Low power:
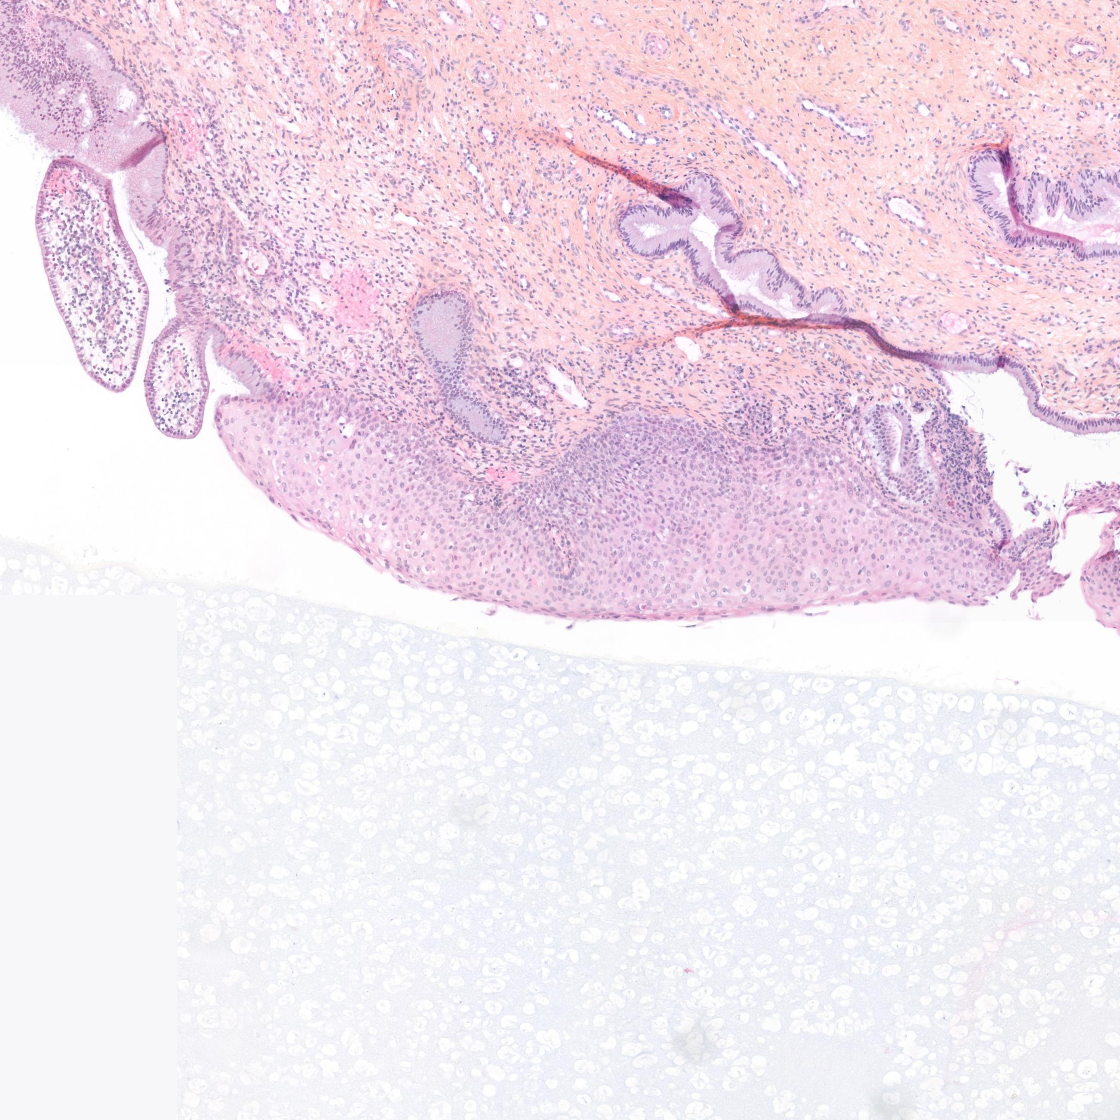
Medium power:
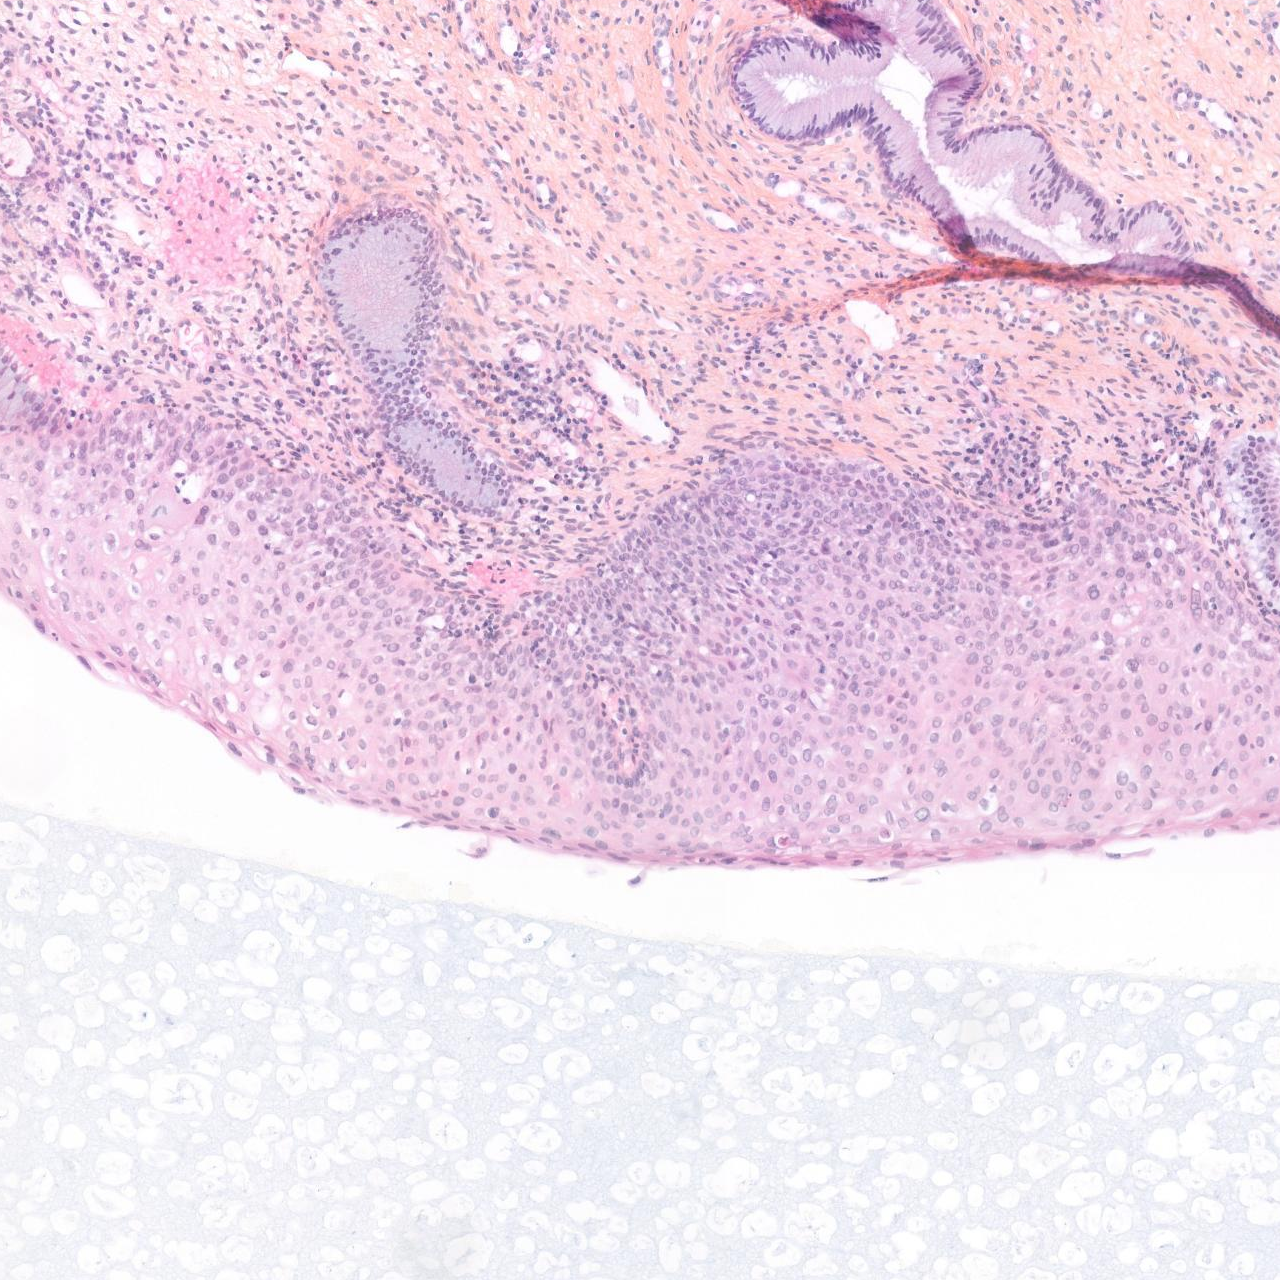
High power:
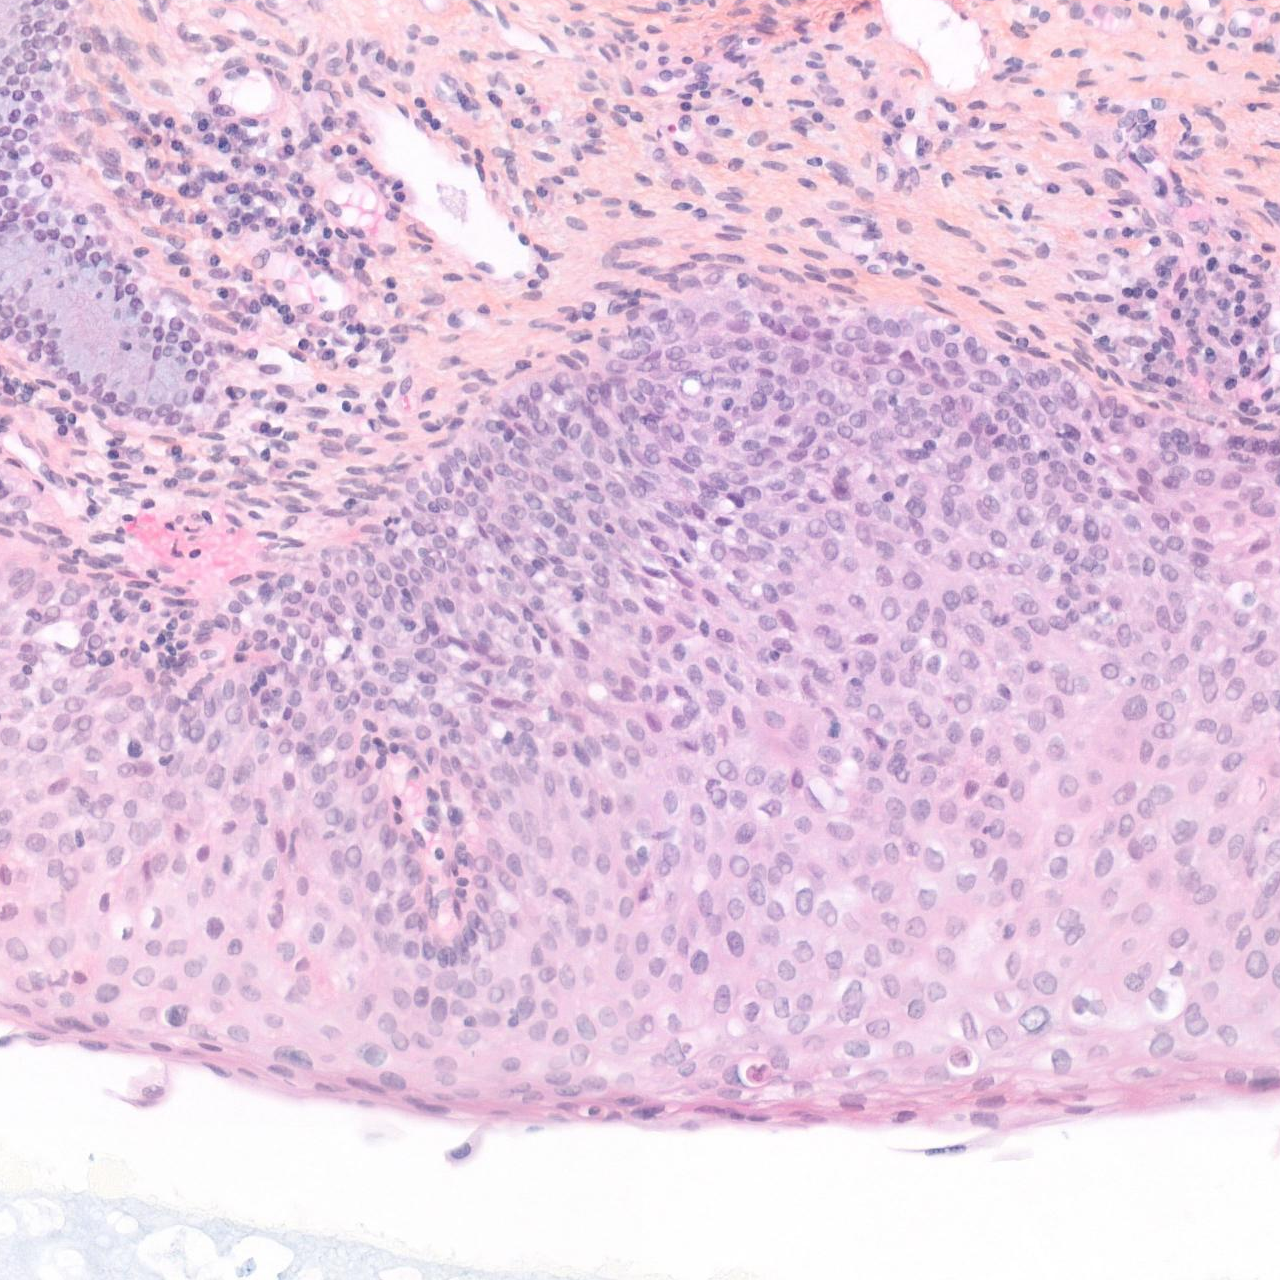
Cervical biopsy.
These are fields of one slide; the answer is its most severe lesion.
Most severe finding on the slide: high-grade squamous intraepithelial lesion.